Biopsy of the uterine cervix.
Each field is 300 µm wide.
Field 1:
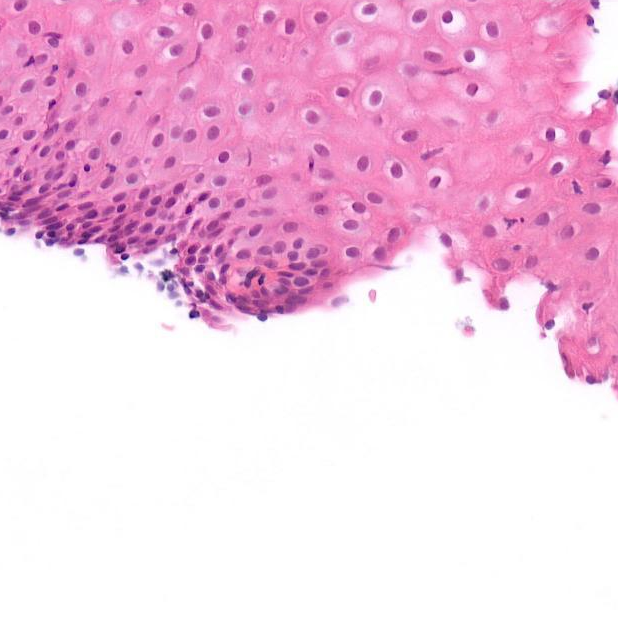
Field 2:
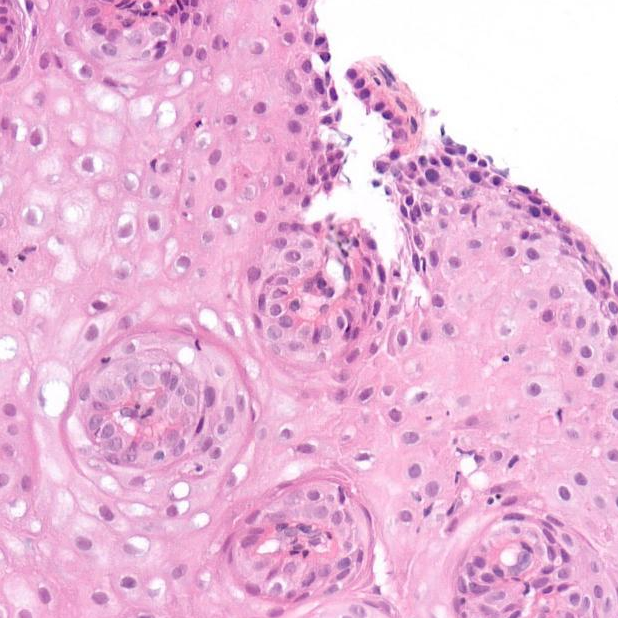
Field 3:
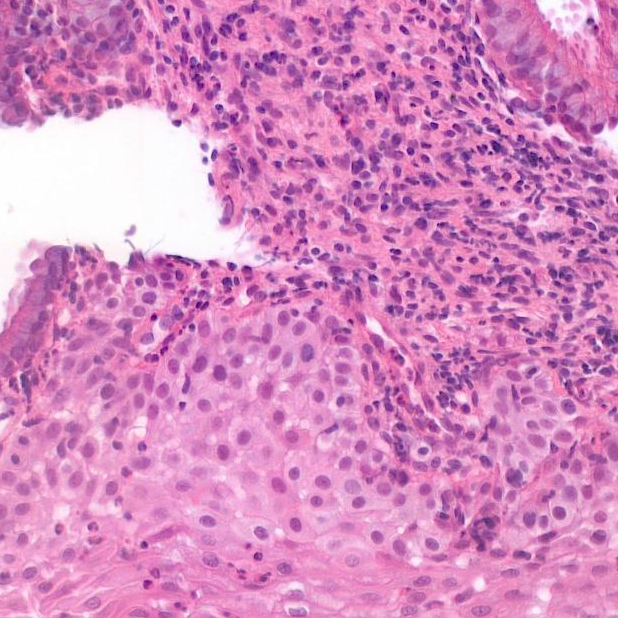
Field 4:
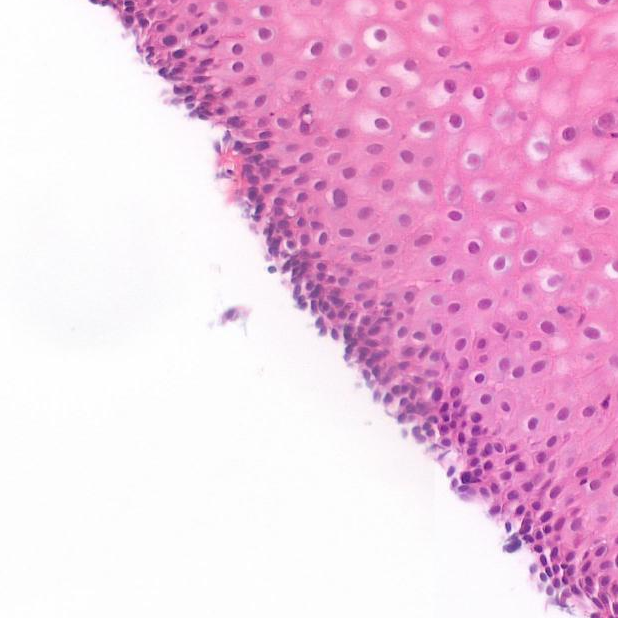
Field 1: benign (normal or subnormal).
Field 2: benign (normal or subnormal).
Field 3: benign (normal or subnormal).
Field 4: benign (normal or subnormal).